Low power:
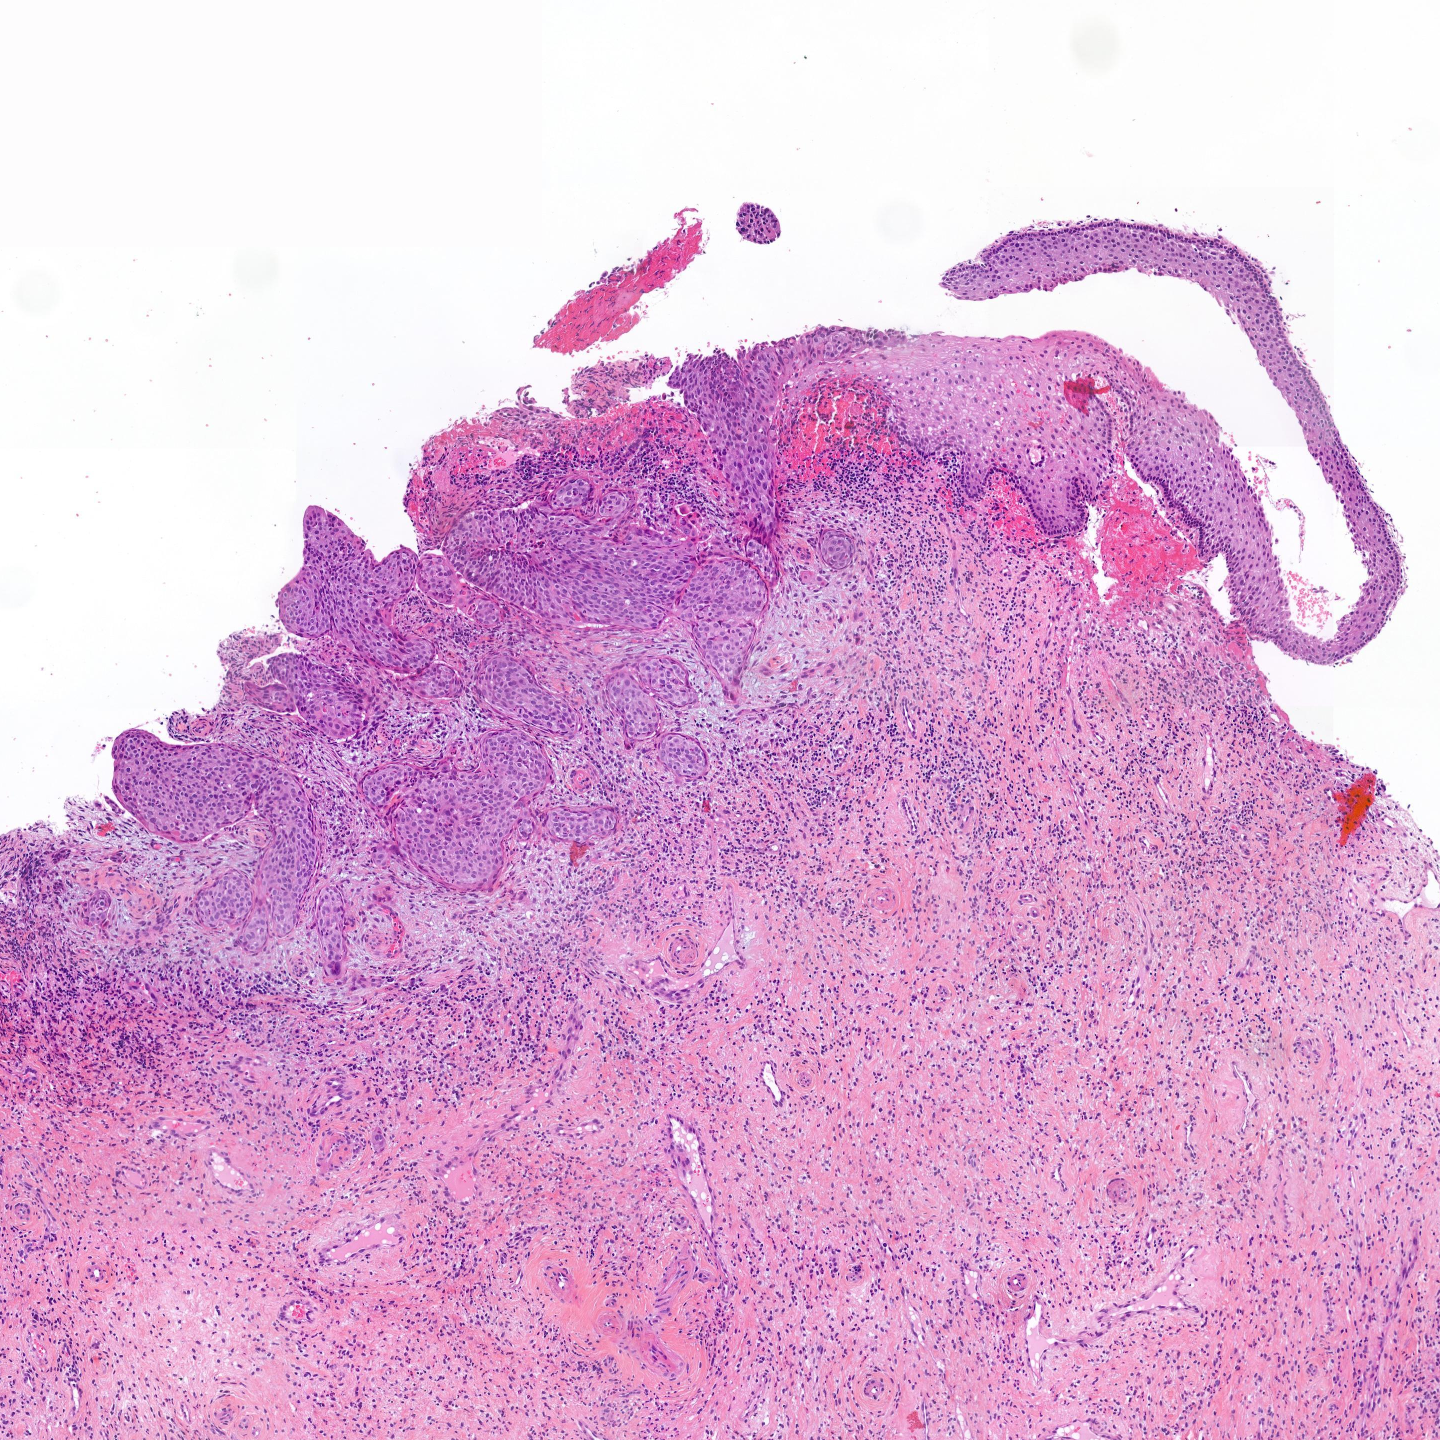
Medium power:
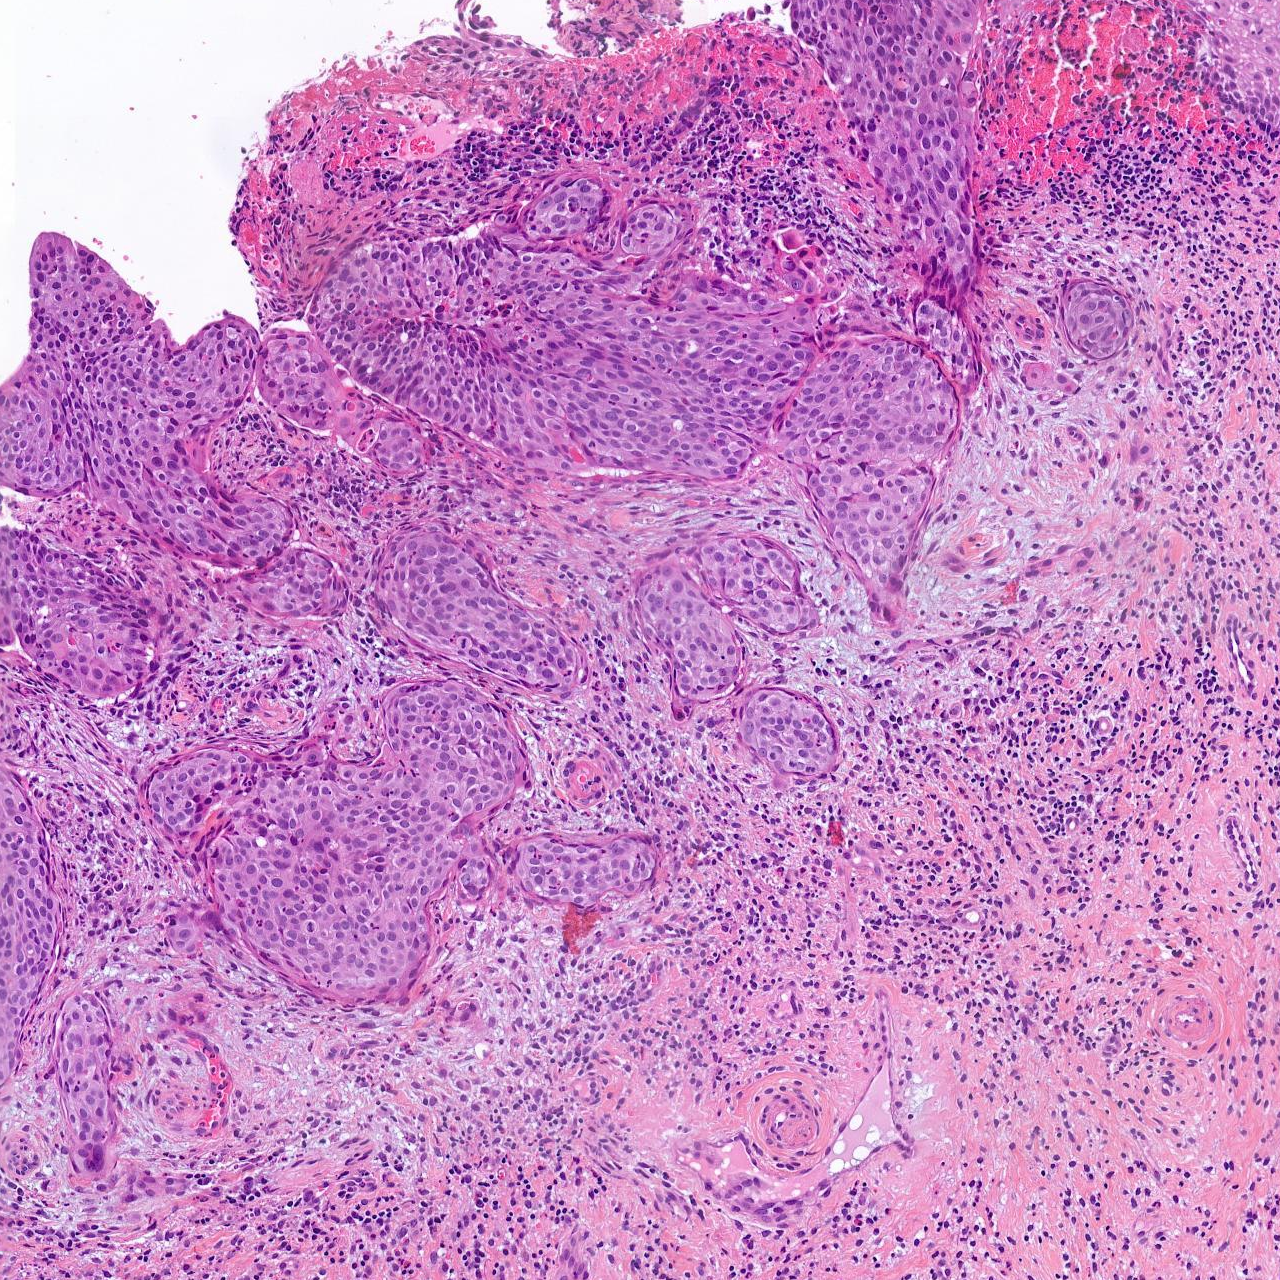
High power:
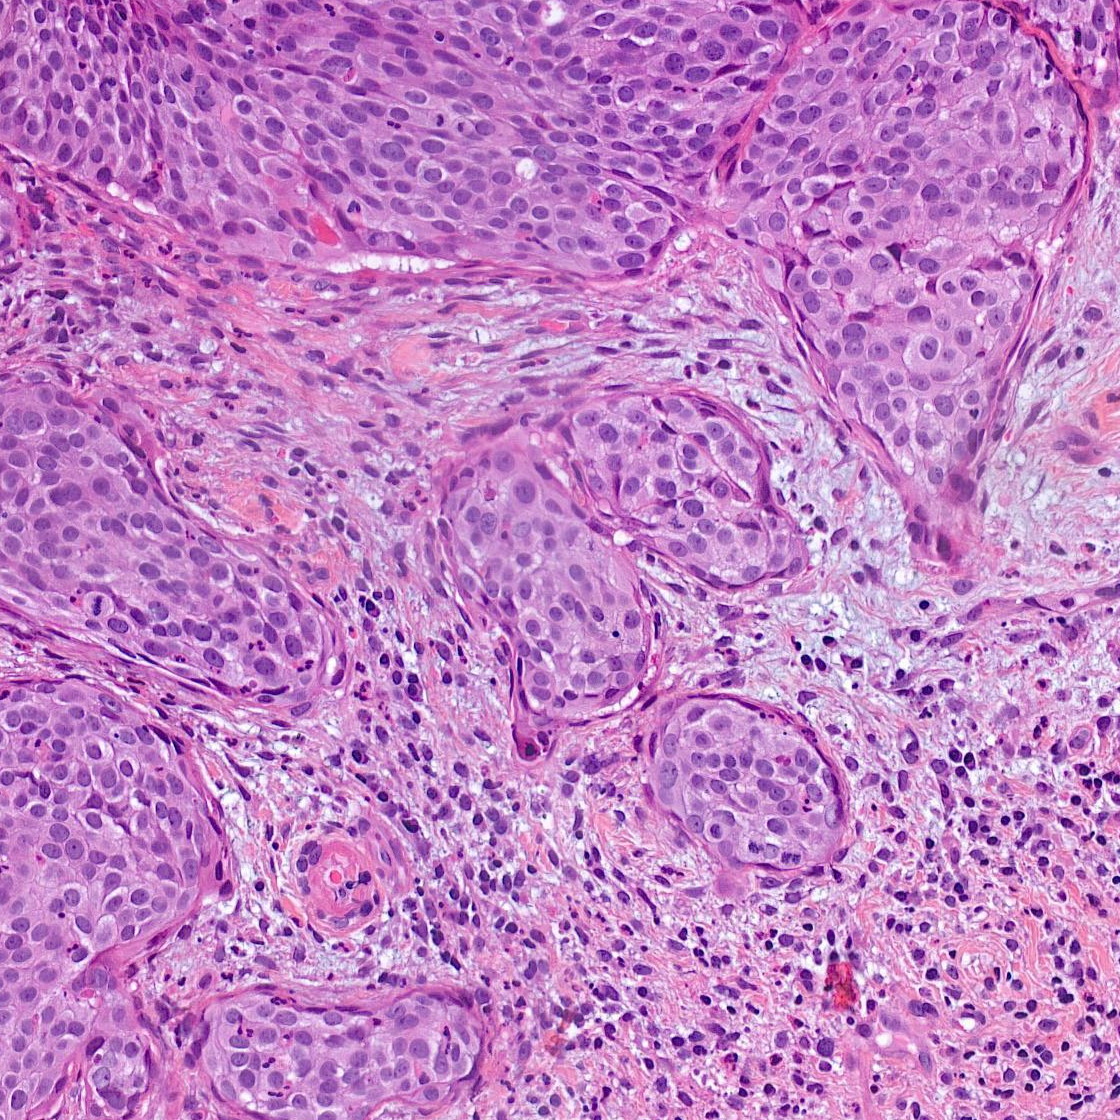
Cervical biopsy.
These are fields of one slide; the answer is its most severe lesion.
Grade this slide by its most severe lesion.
Slide grade: invasive cancer (squamous carcinoma).